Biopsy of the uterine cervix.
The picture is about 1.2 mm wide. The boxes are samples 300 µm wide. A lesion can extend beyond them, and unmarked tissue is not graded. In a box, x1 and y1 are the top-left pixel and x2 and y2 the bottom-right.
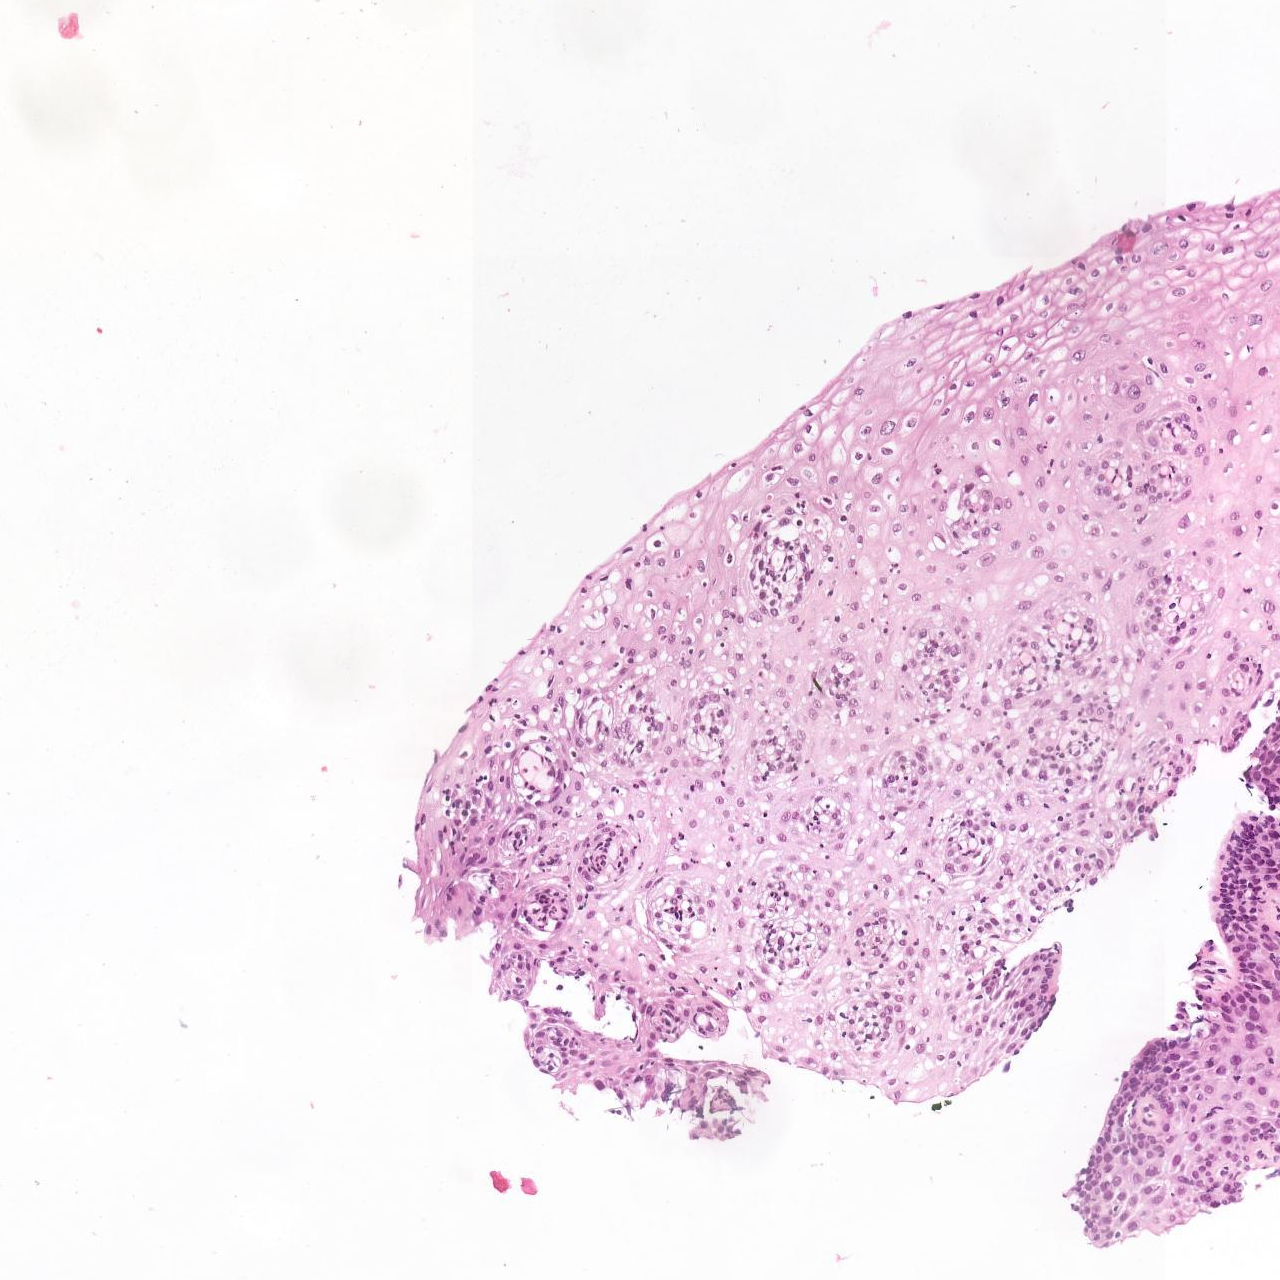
Benign: x1=917 y1=447 x2=1226 y2=756; x1=477 y1=686 x2=787 y2=995